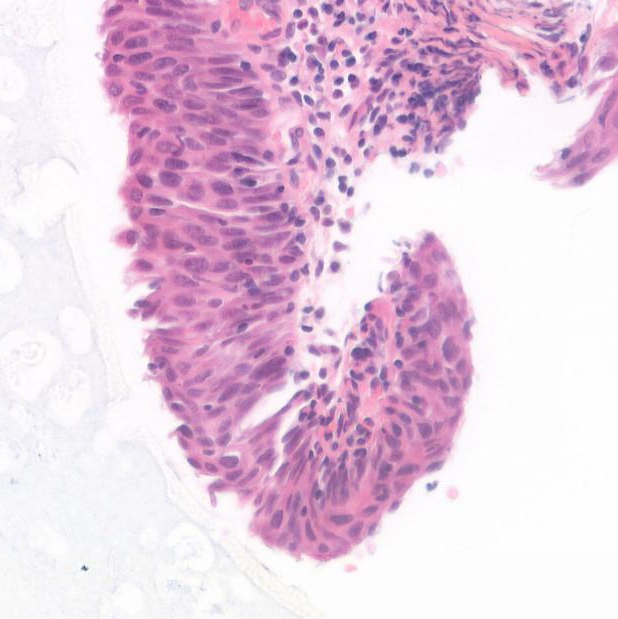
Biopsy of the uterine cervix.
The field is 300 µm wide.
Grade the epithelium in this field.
High-grade squamous intraepithelial lesion.